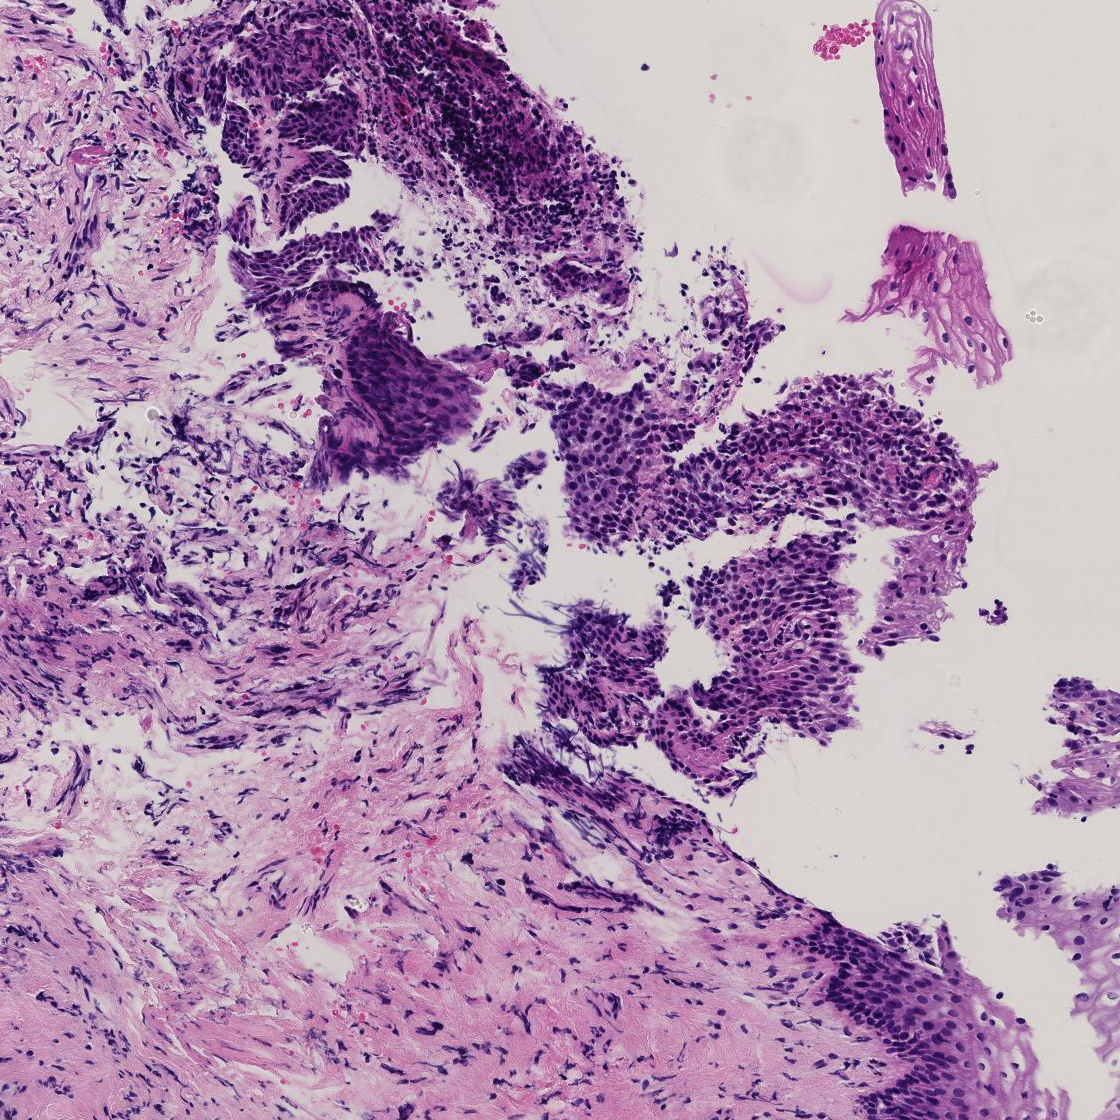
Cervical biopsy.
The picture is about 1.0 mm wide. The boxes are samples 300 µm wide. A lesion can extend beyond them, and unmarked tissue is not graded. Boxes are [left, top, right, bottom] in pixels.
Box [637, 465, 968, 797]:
HSIL (high-grade squamous intraepithelial lesion).
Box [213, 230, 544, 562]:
HSIL (high-grade squamous intraepithelial lesion).